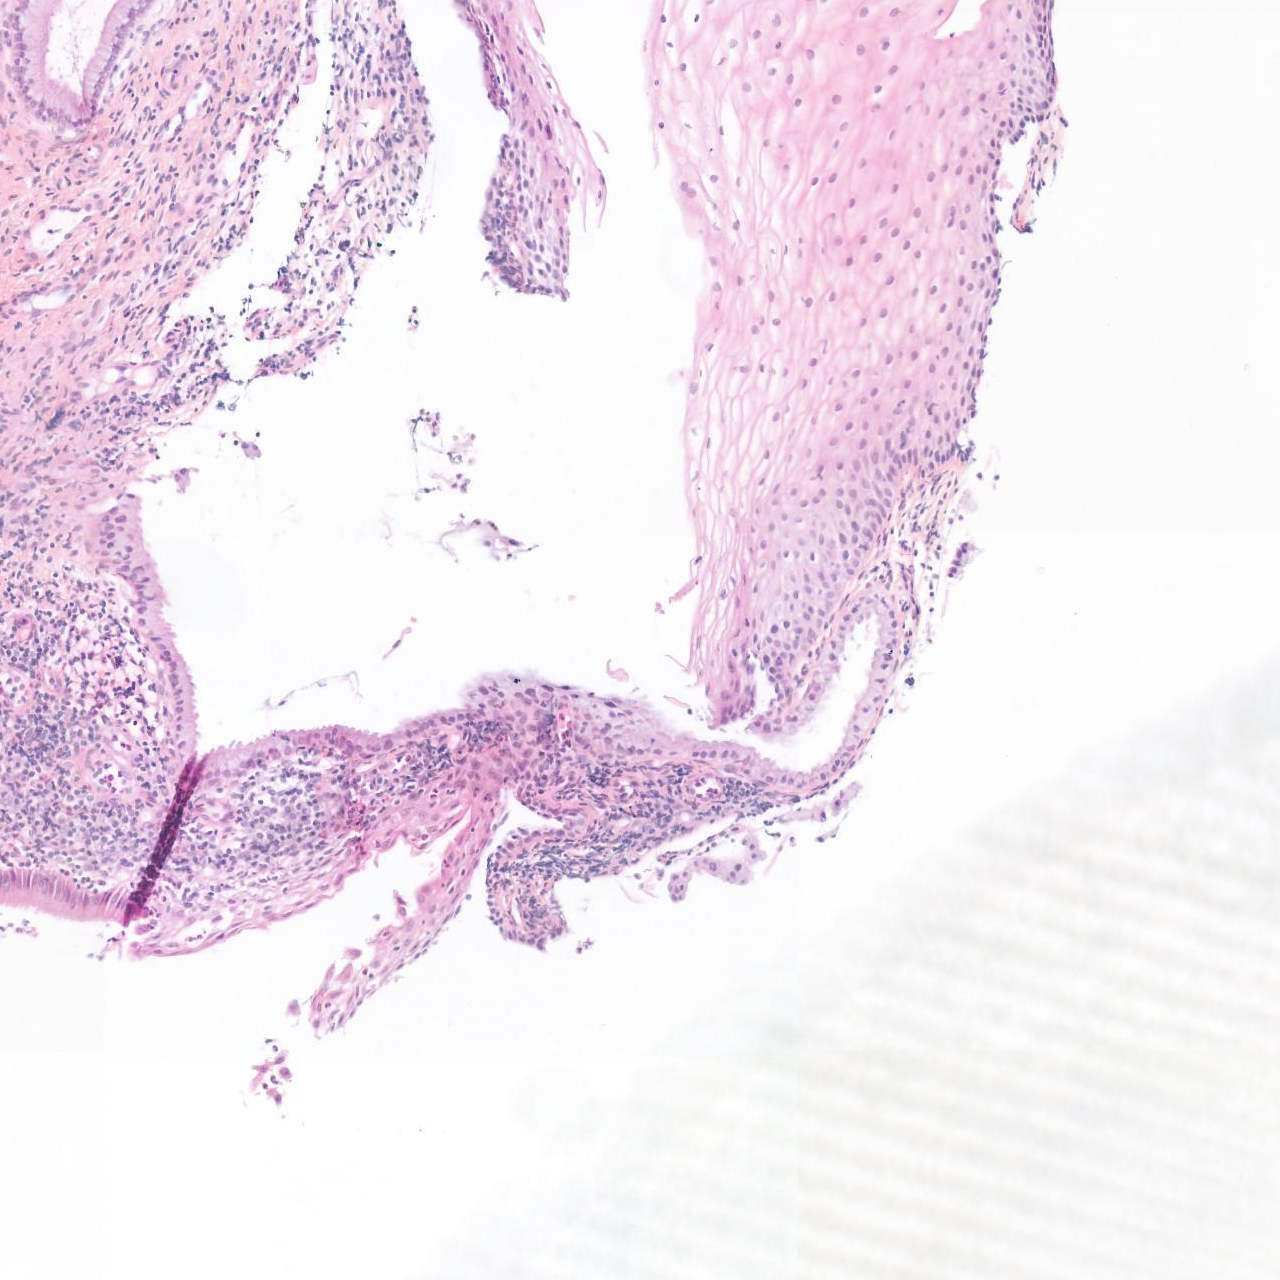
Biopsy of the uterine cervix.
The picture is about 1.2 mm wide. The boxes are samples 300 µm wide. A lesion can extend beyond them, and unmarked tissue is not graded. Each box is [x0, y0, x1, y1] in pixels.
Benign (normal or subnormal): [842, 114, 1152, 424]; [597, 488, 907, 797]